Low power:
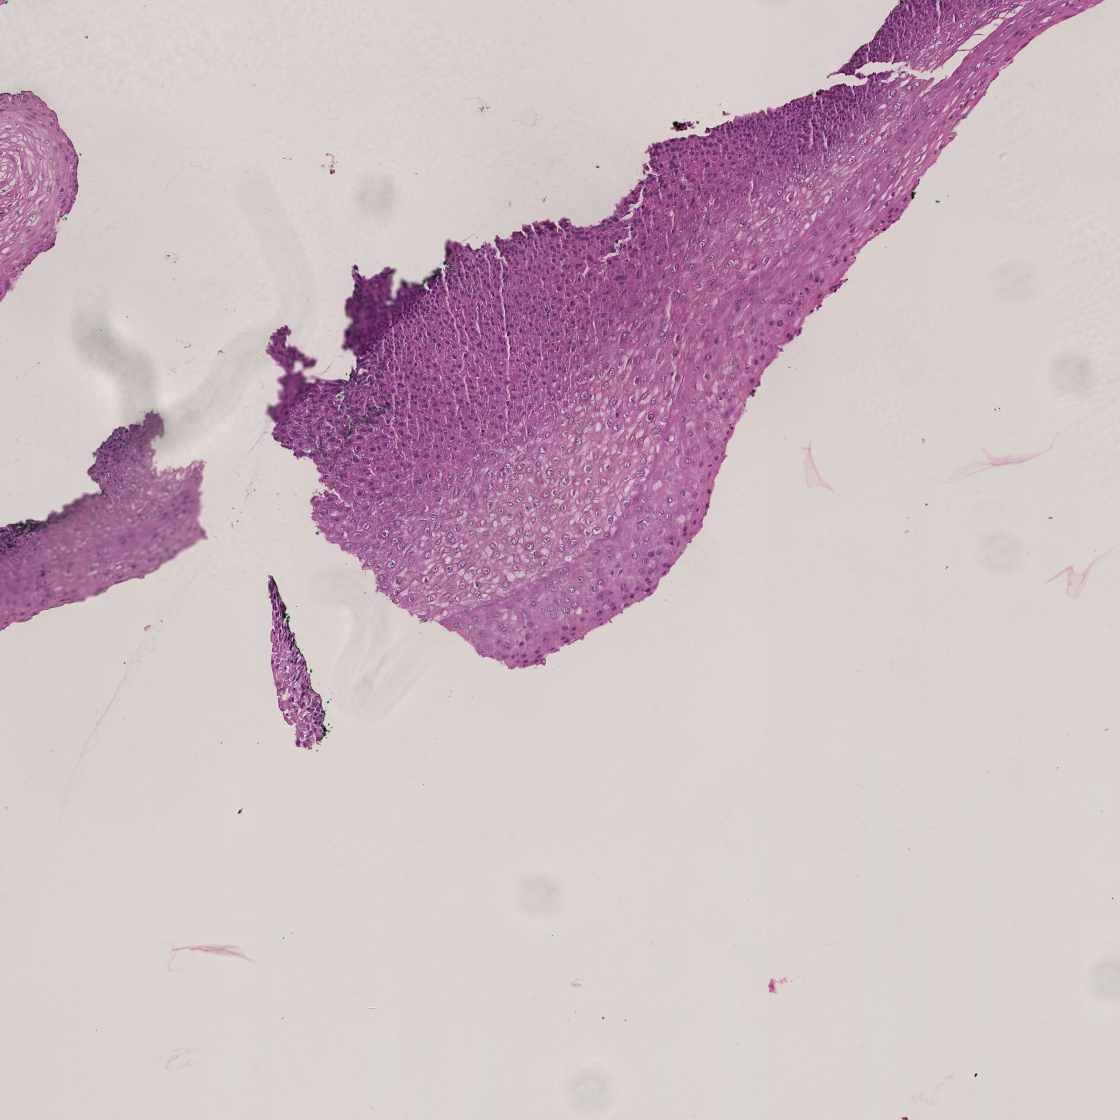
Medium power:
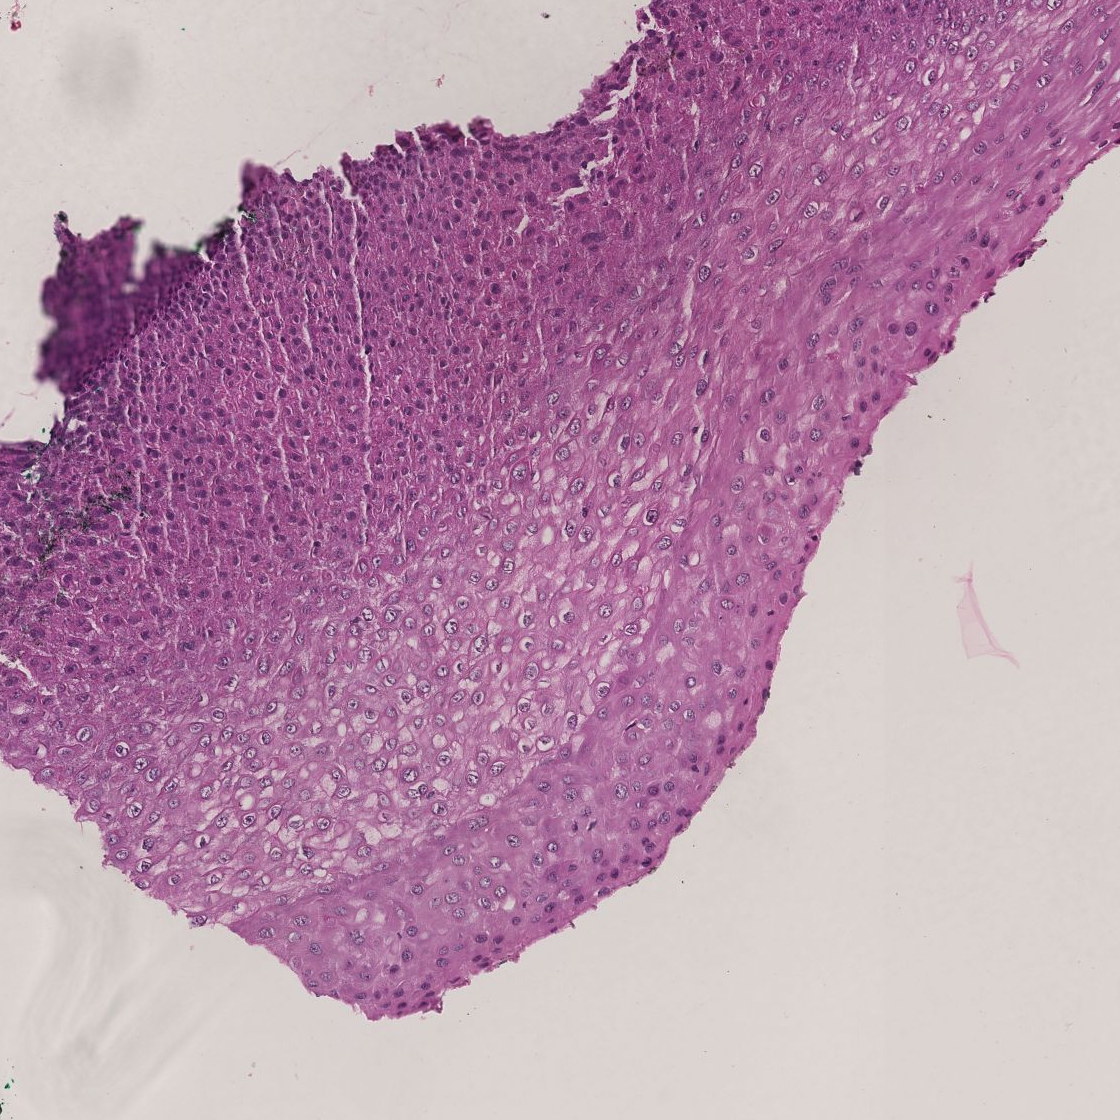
Cone excision of the uterine cervix.
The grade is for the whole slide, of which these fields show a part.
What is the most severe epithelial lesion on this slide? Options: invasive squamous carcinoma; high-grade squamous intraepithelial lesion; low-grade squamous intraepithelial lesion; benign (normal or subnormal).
Low-grade squamous intraepithelial lesion.